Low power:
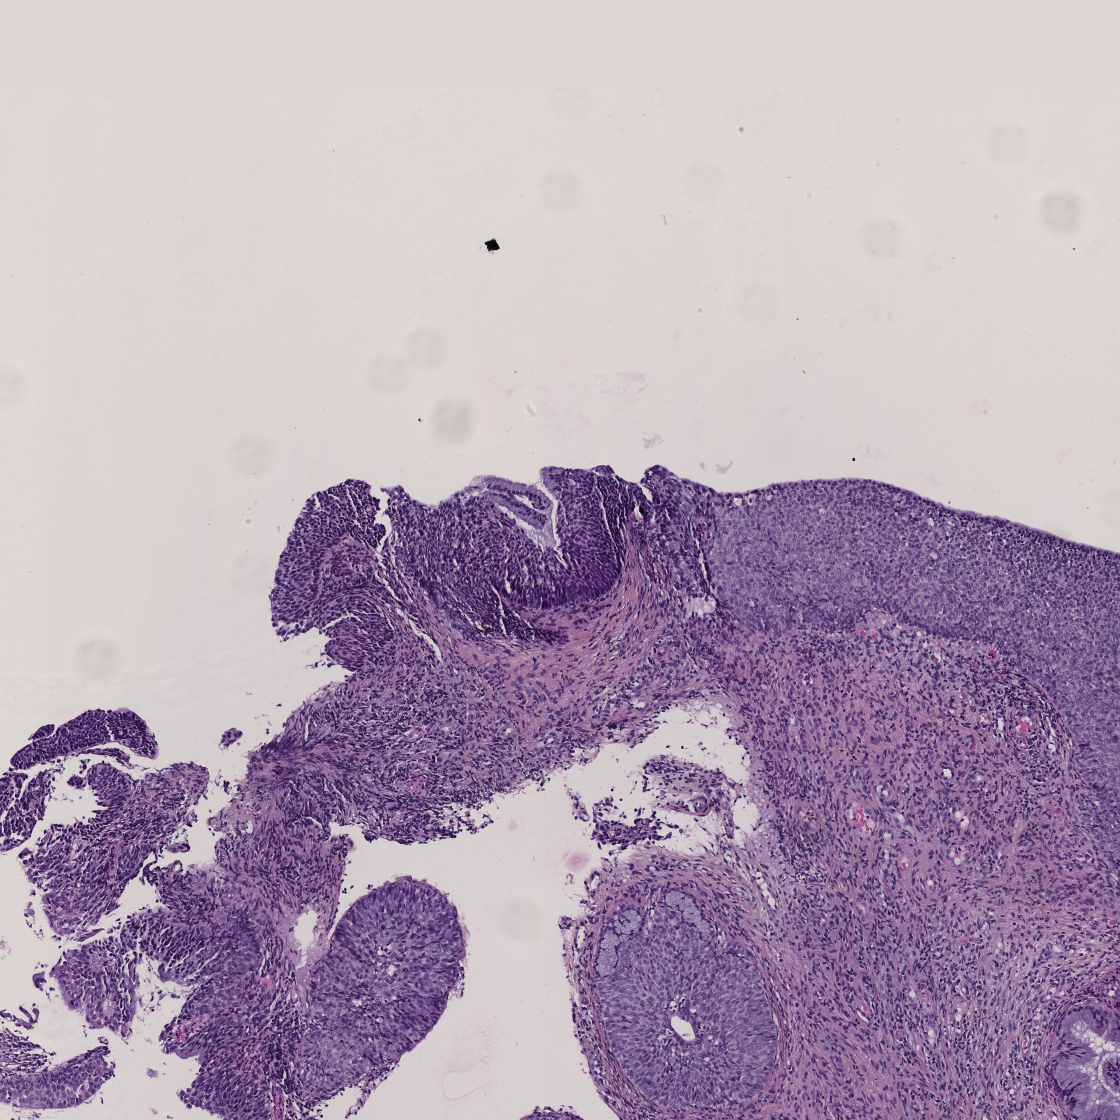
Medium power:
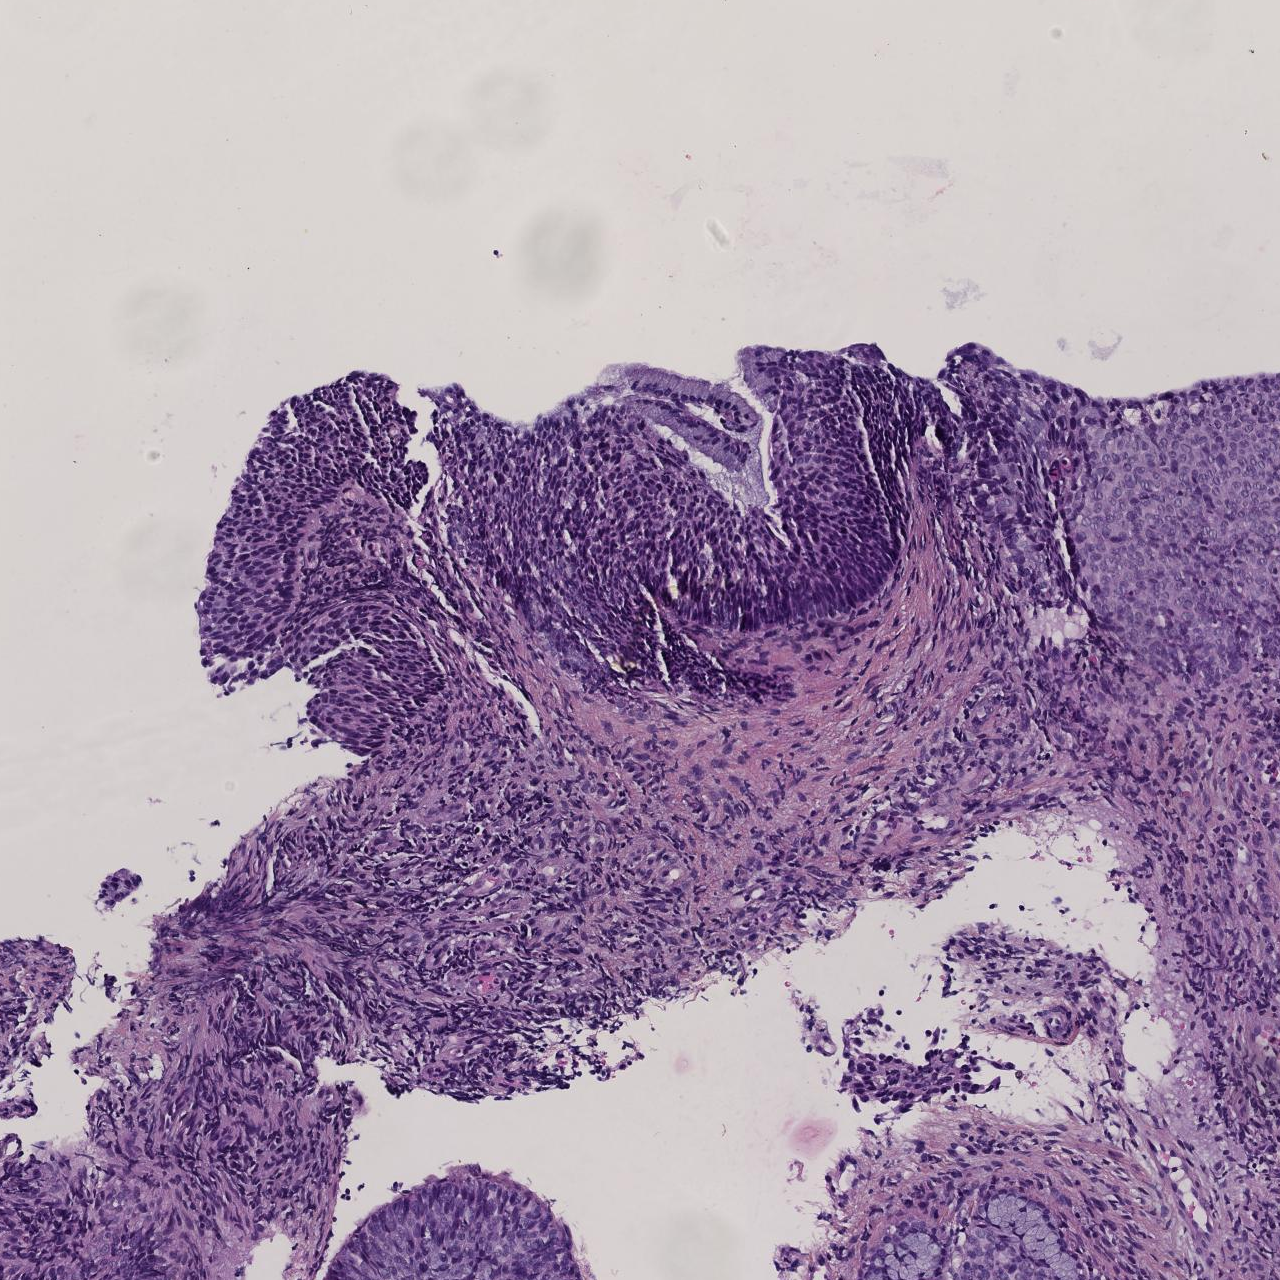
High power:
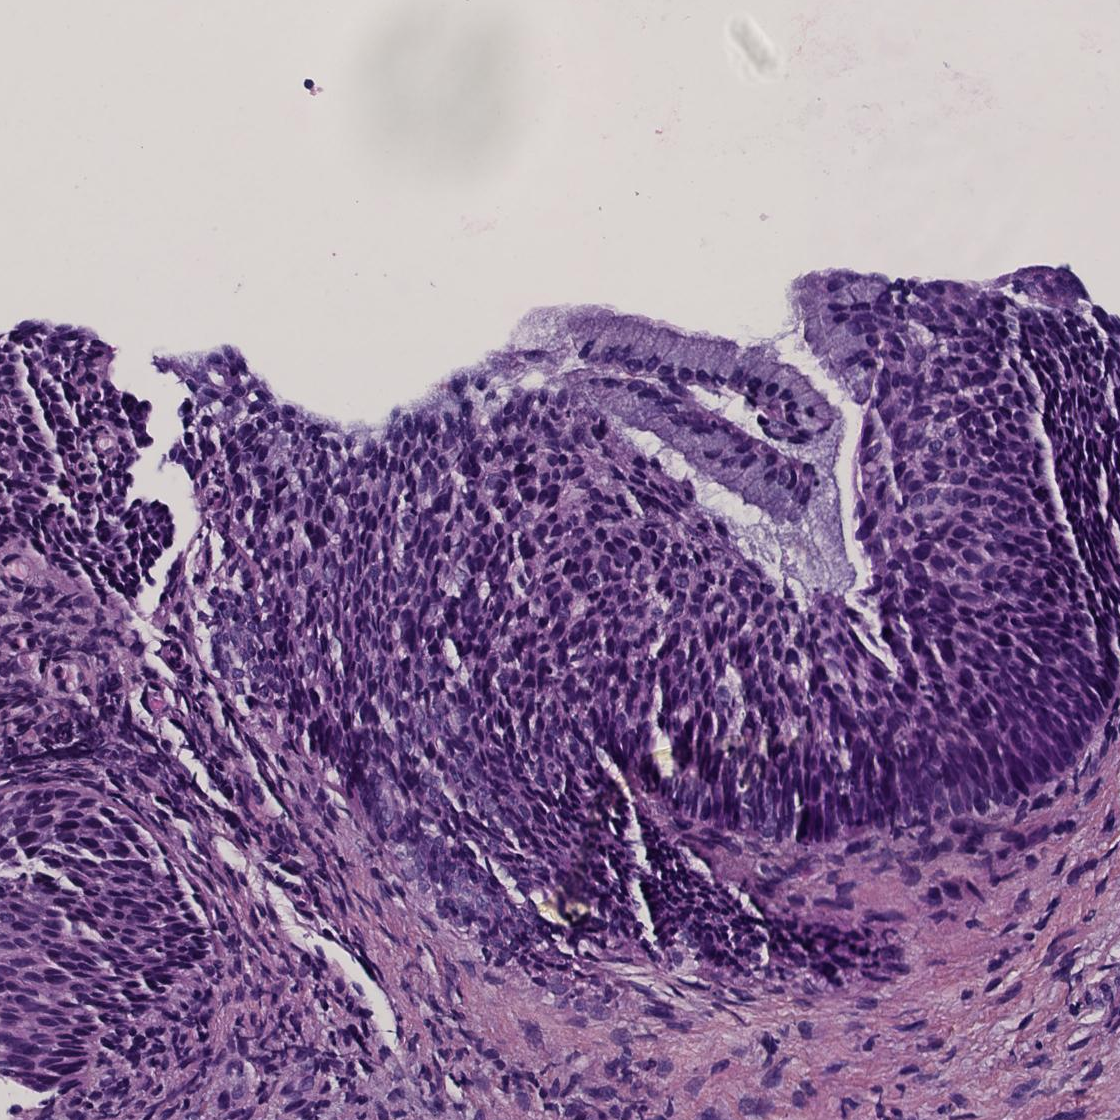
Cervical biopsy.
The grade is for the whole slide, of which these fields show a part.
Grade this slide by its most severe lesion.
Most severe finding on the slide: high-grade squamous intraepithelial lesion.